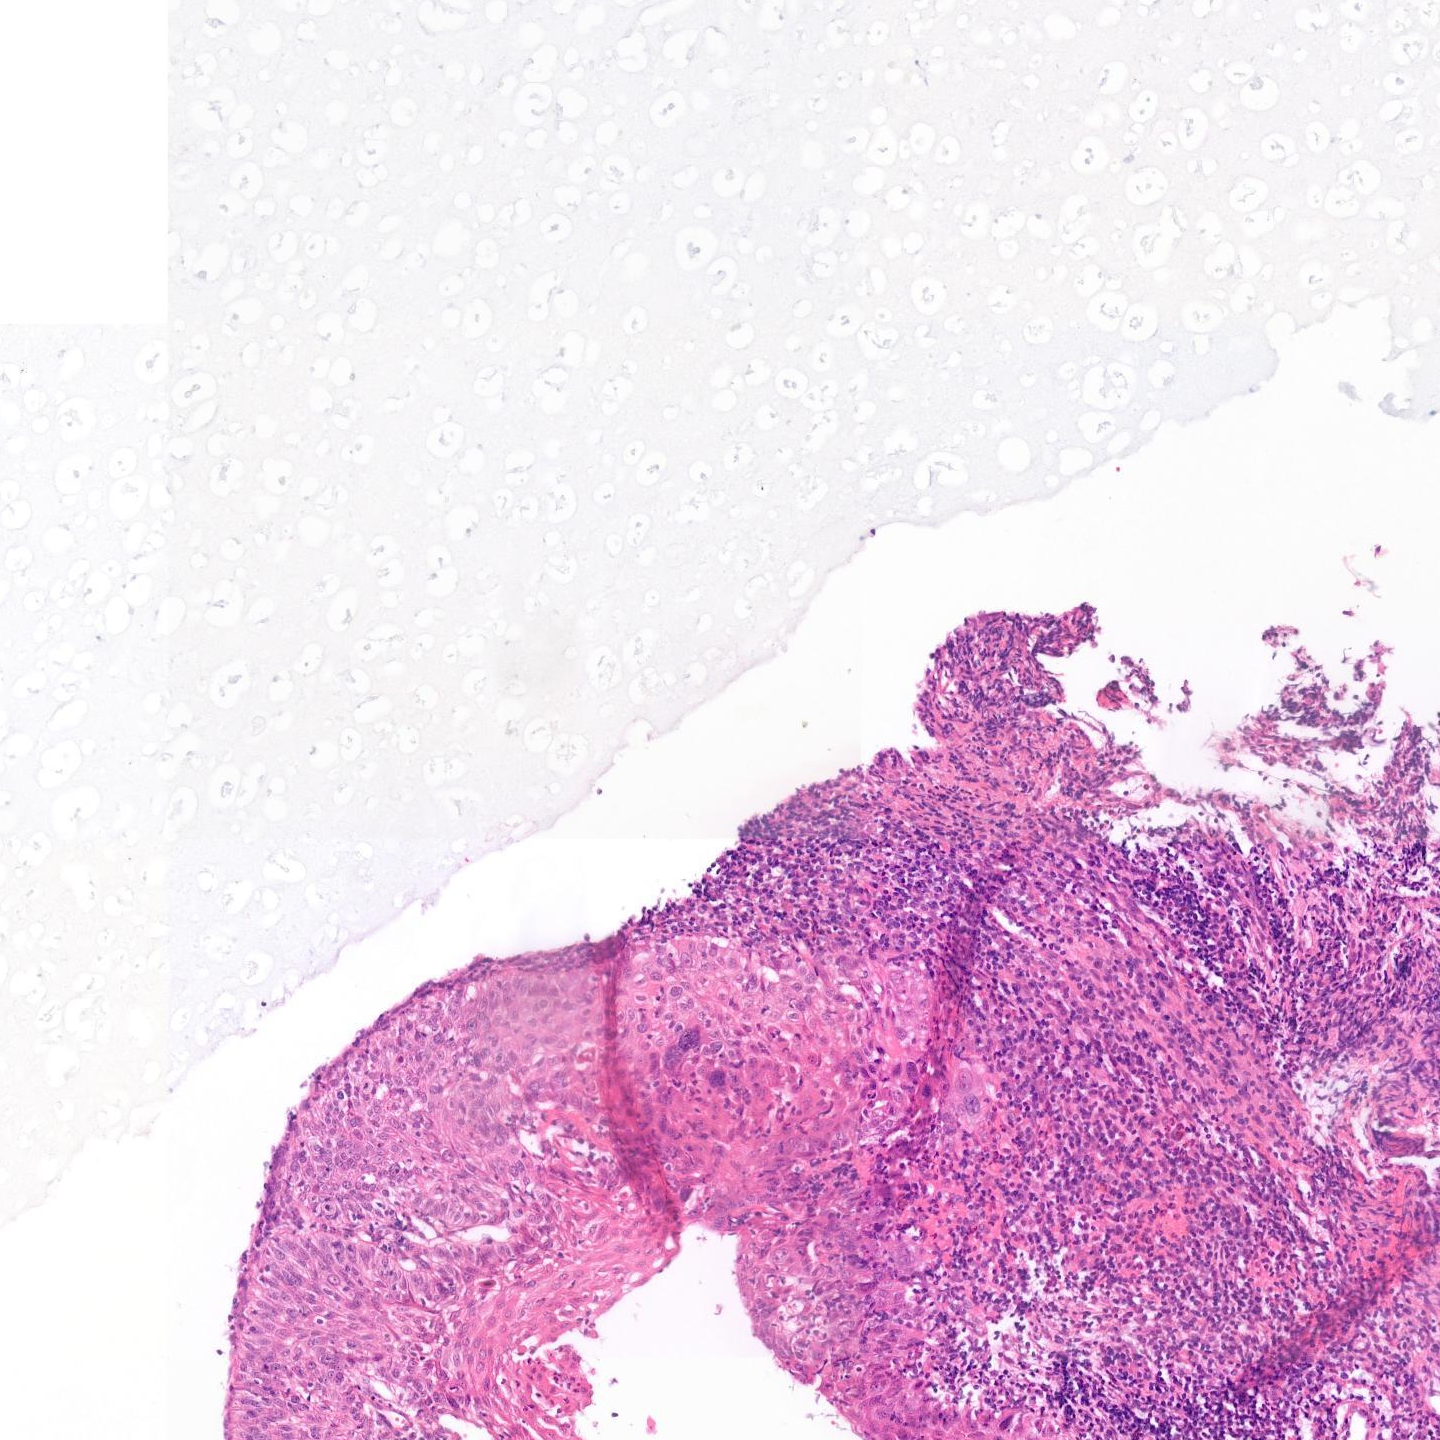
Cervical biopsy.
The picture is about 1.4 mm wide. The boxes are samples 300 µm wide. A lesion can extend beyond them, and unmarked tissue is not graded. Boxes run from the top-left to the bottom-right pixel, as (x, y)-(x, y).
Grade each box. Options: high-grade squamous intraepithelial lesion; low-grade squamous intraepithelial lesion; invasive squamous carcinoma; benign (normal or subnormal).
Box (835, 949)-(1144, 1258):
Invasive squamous carcinoma.